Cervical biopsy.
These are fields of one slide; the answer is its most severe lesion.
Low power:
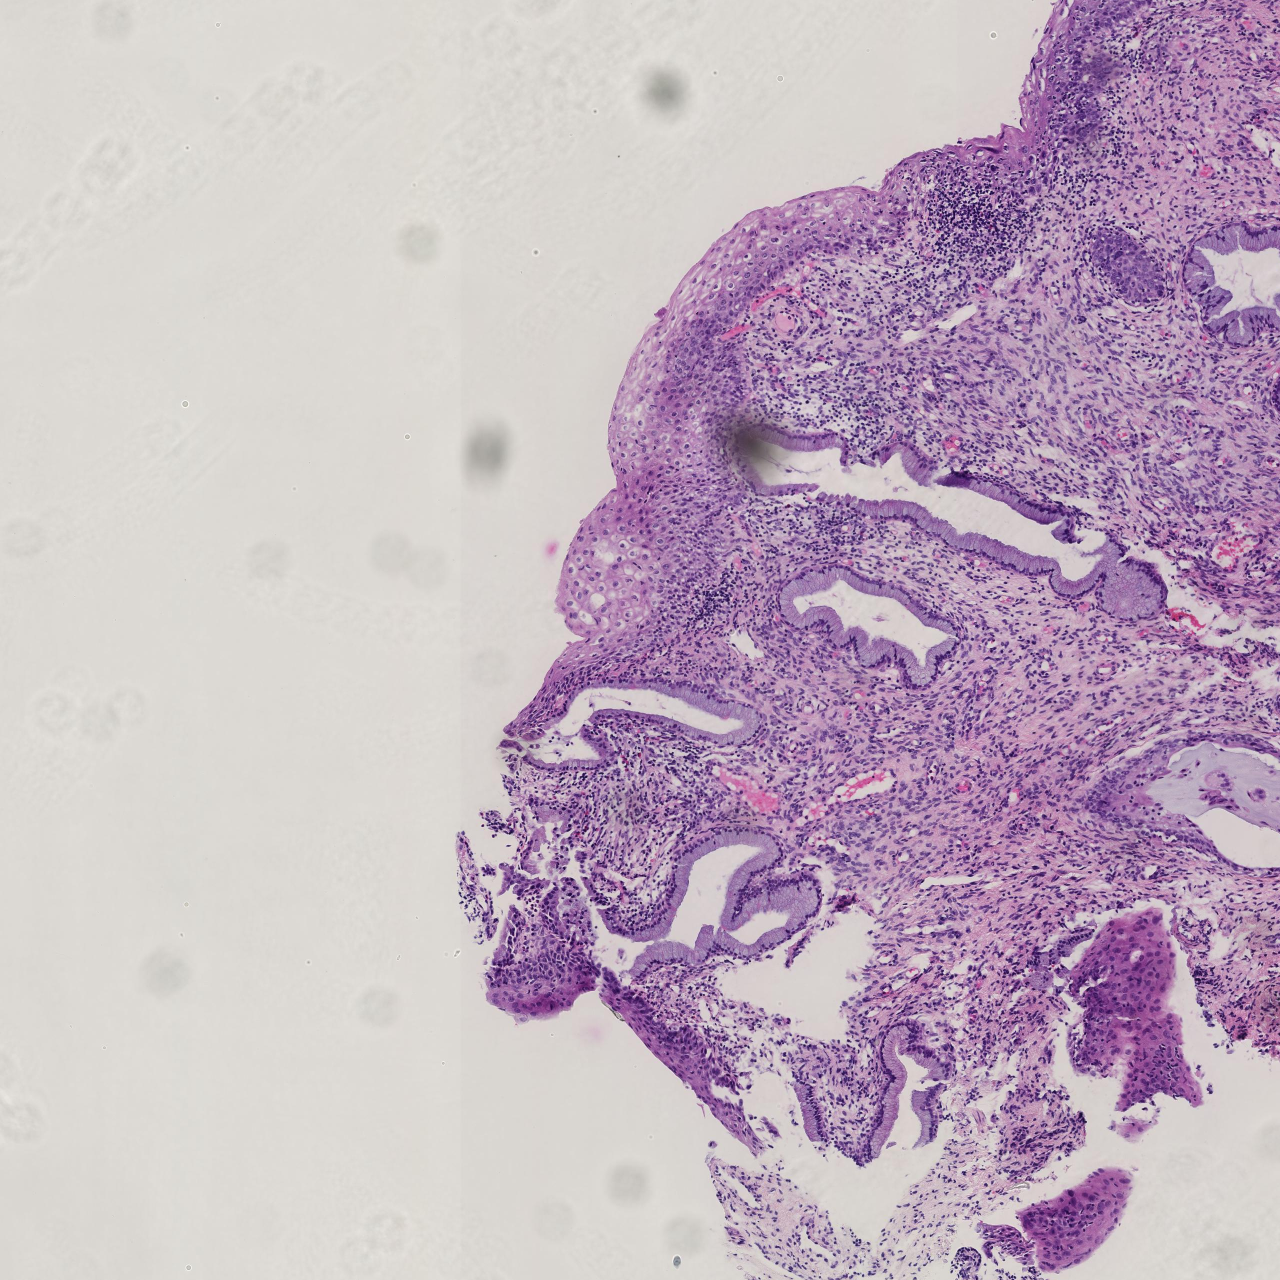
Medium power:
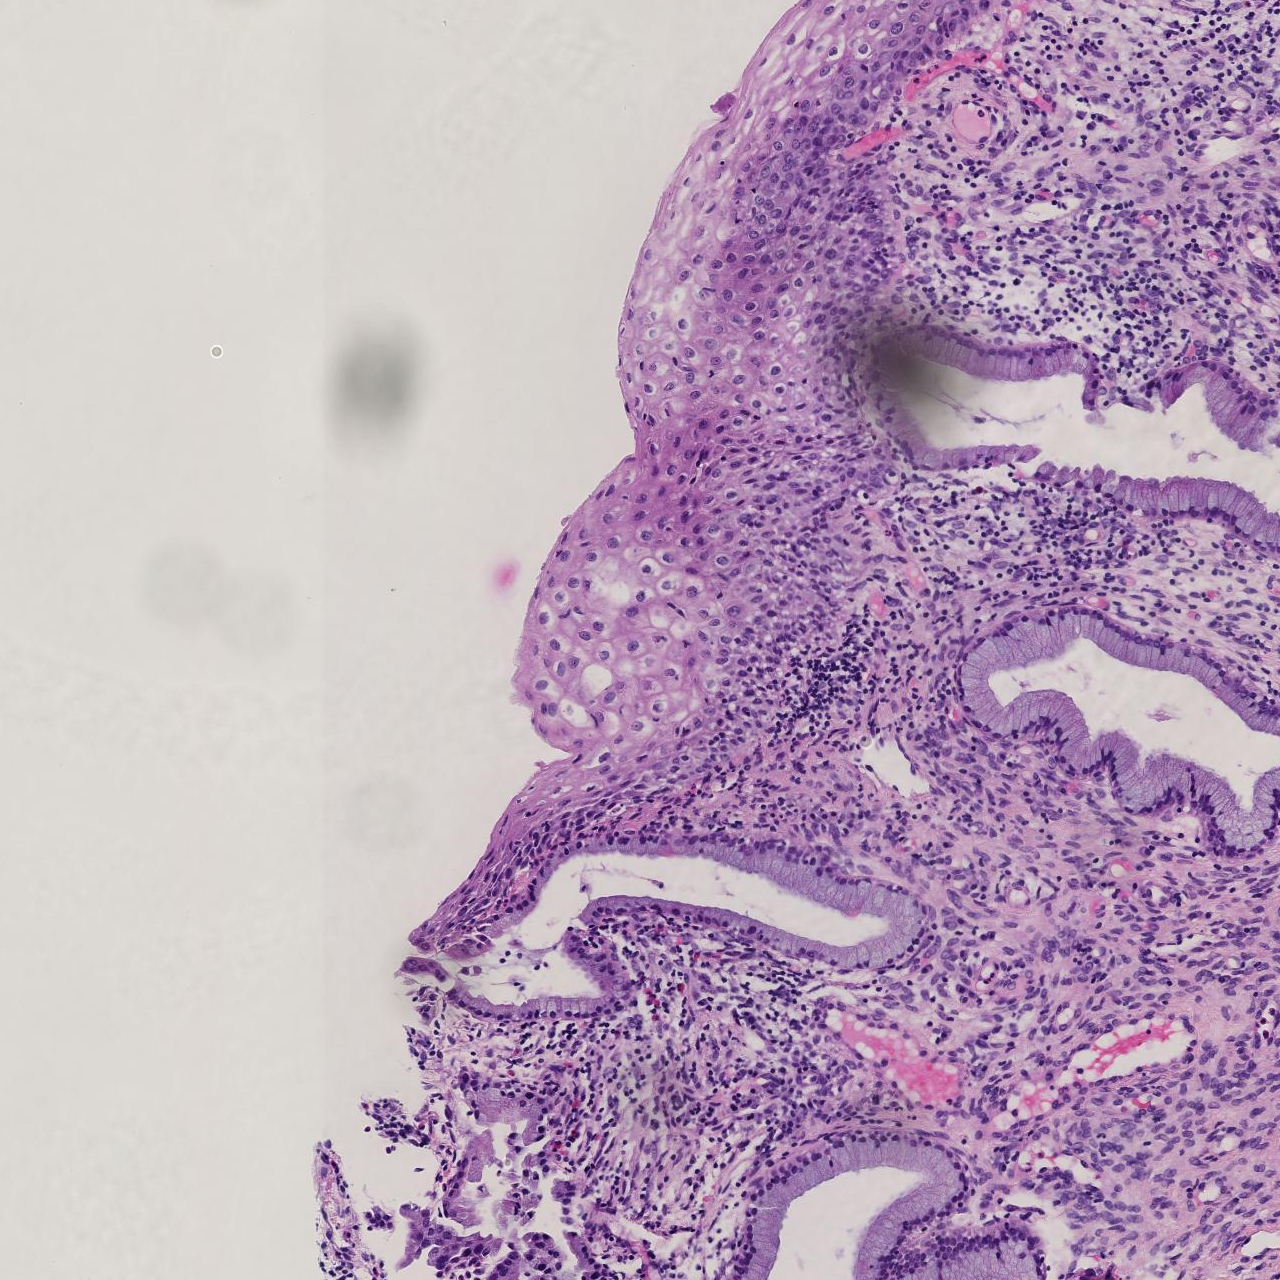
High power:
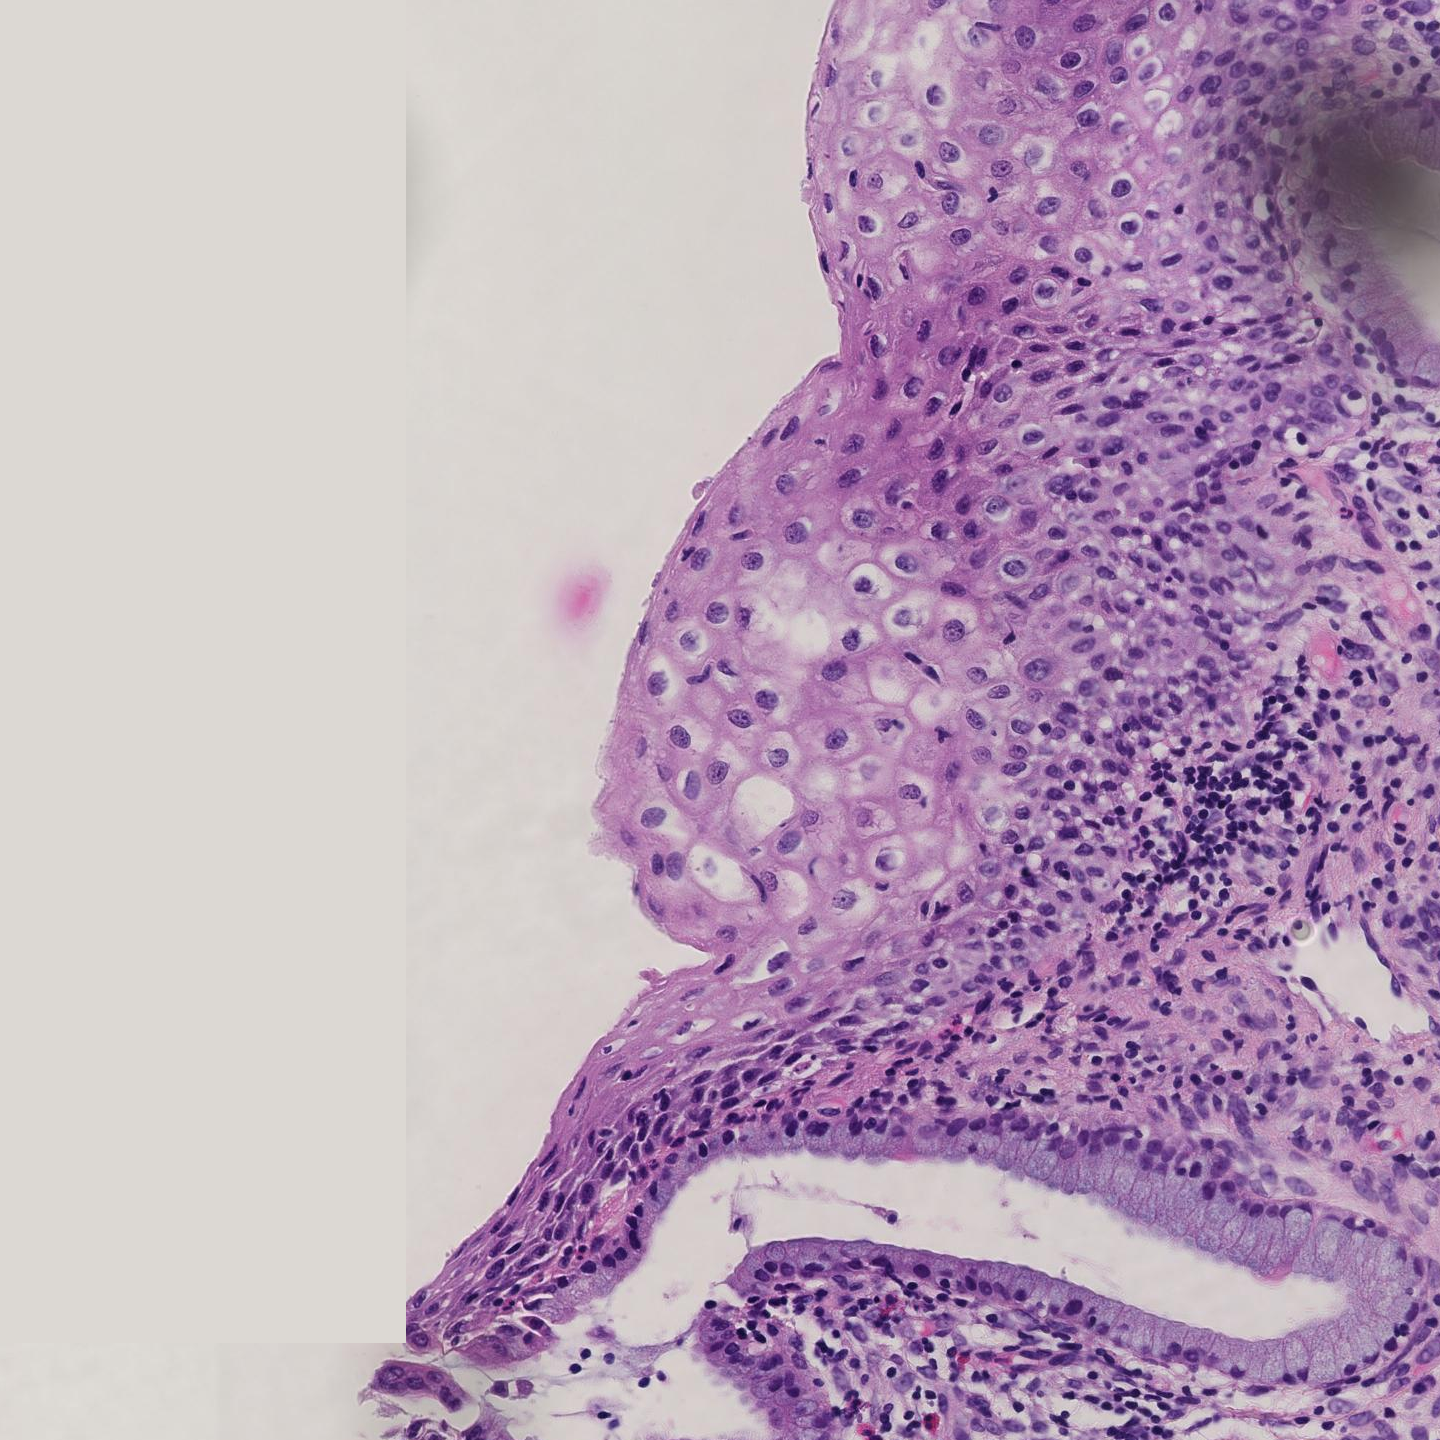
Low-grade squamous intraepithelial lesion.